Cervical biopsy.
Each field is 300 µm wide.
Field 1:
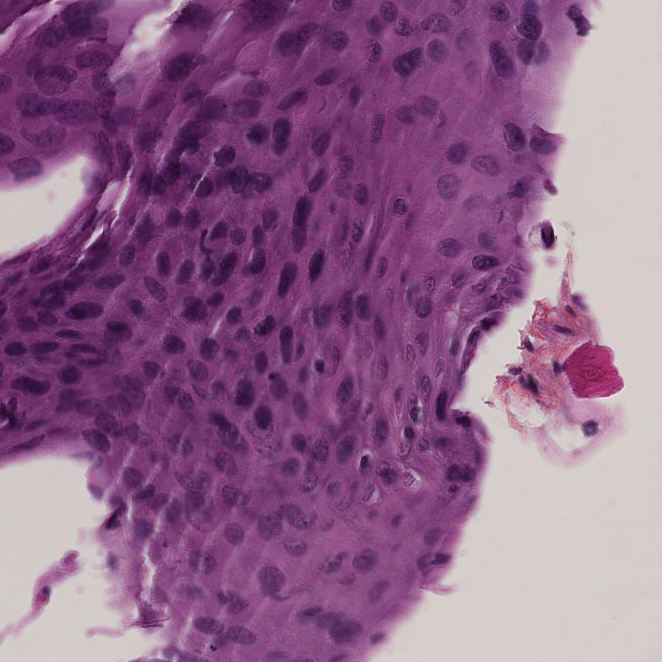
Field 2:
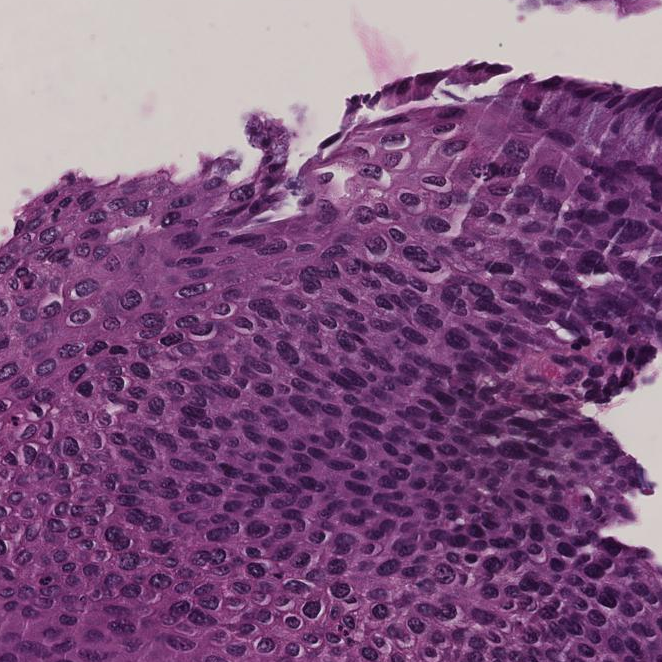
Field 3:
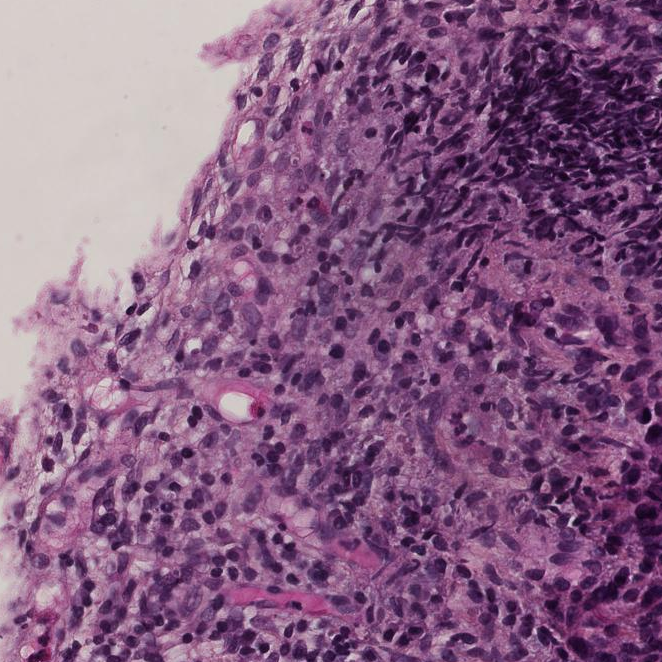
Field 1: HSIL (high-grade squamous intraepithelial lesion).
Field 2: HSIL (high-grade squamous intraepithelial lesion).
Field 3: HSIL (high-grade squamous intraepithelial lesion).